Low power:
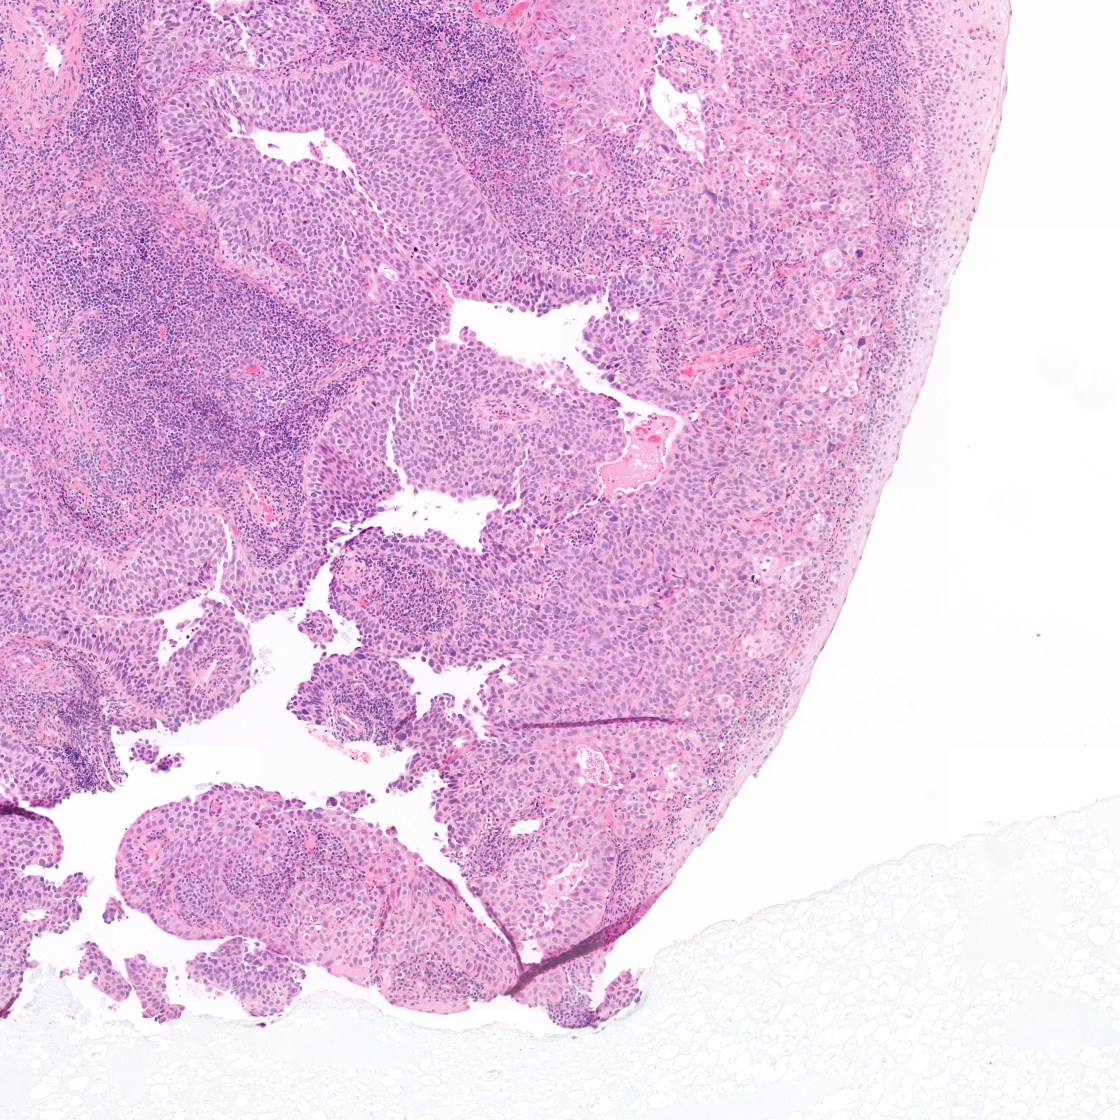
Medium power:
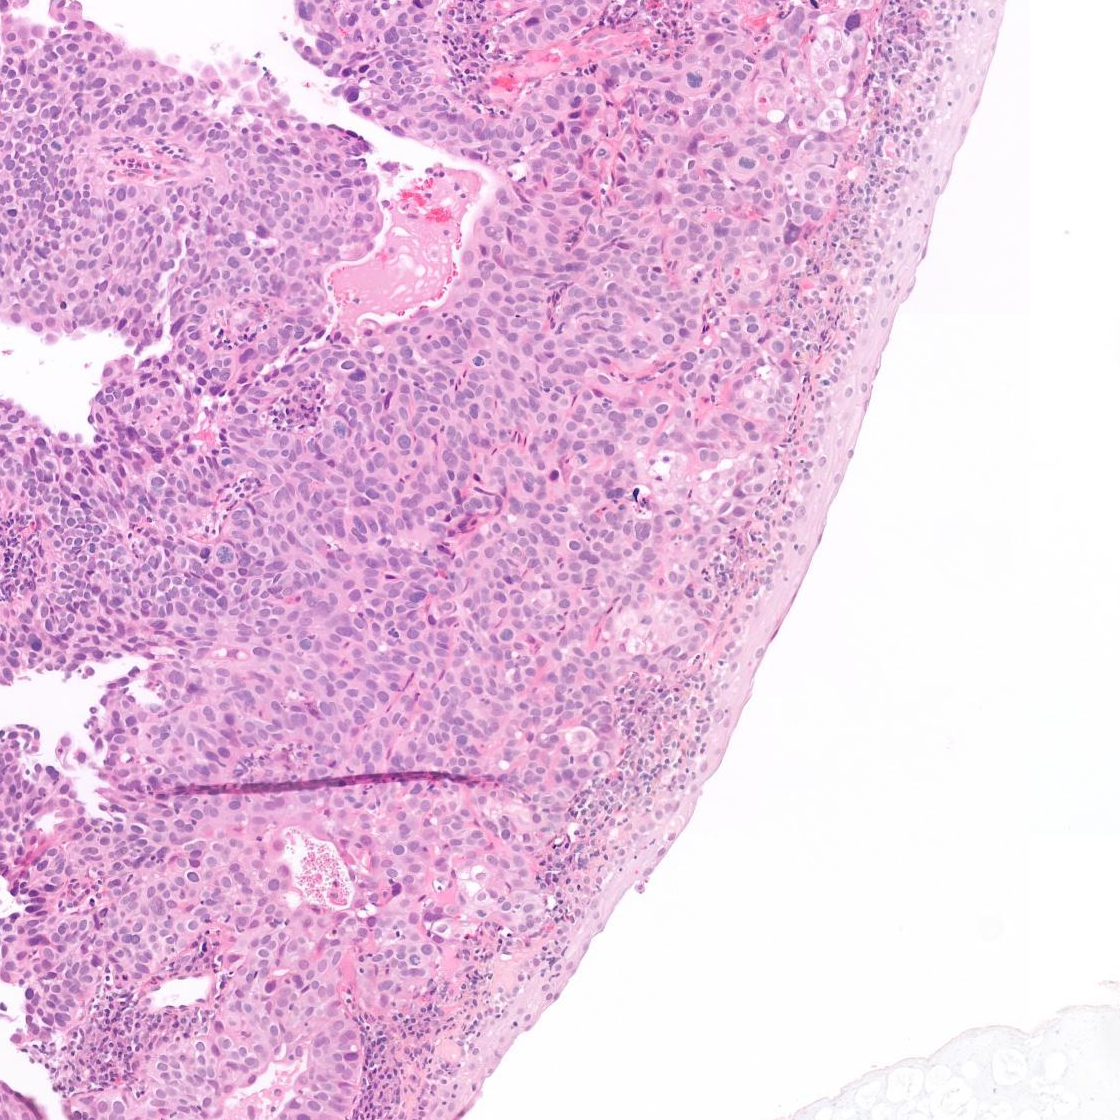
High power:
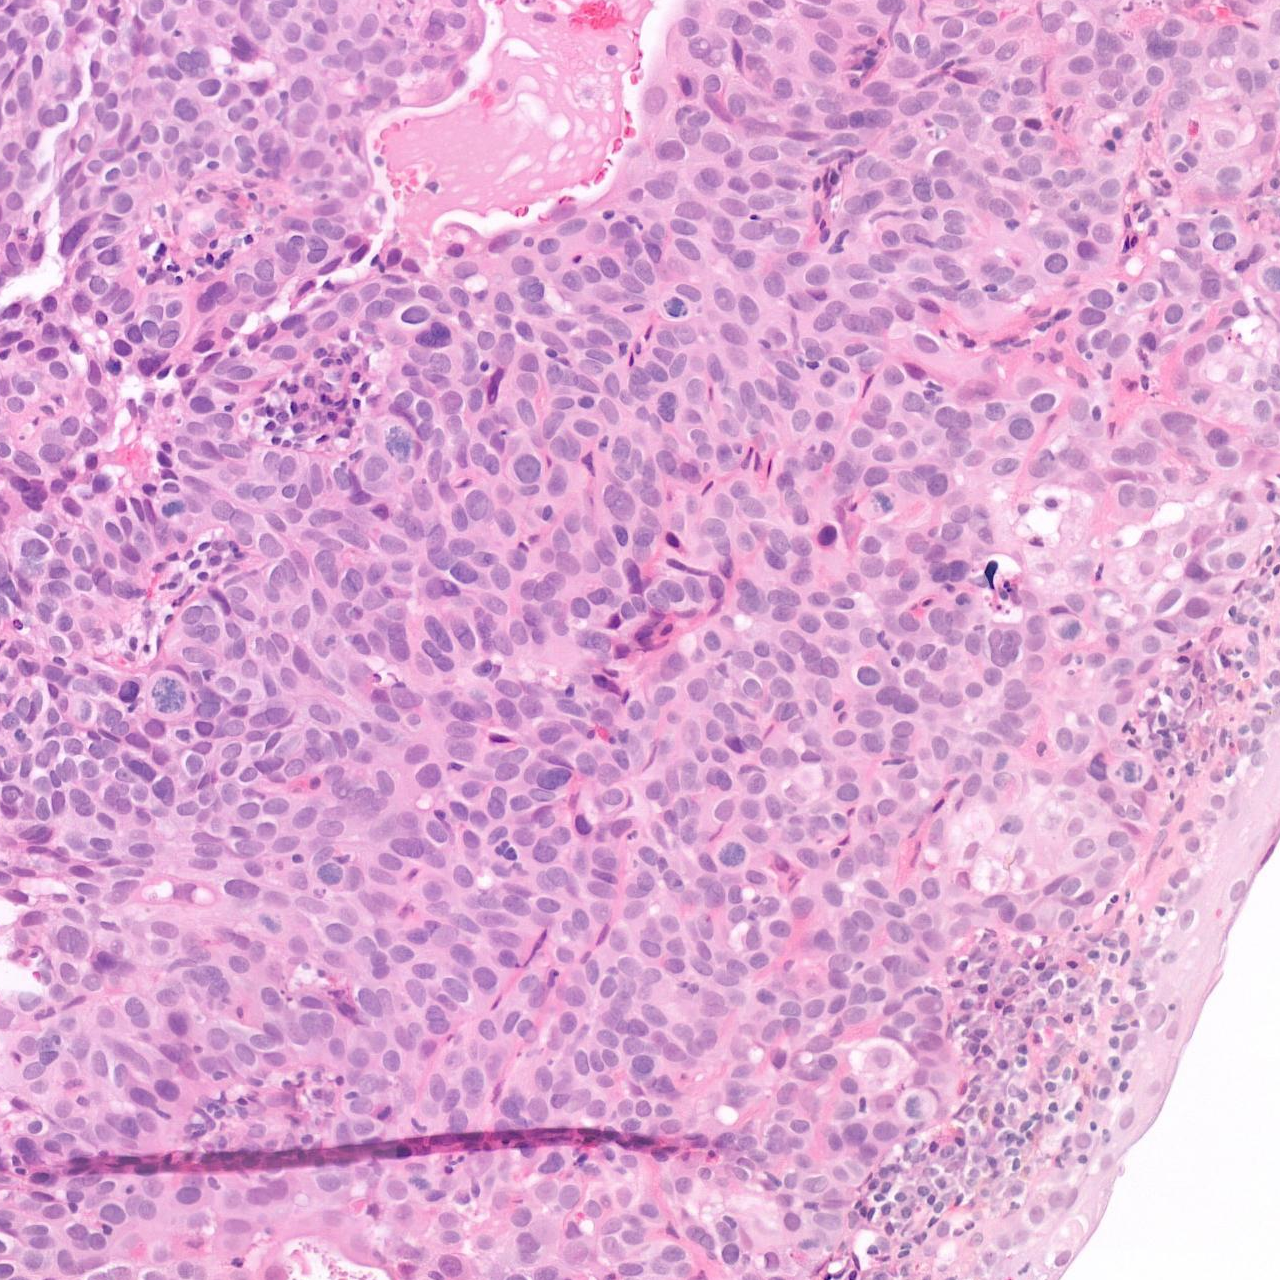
Biopsy of the uterine cervix.
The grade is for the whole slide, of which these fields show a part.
Most severe finding on the slide: invasive squamous carcinoma.